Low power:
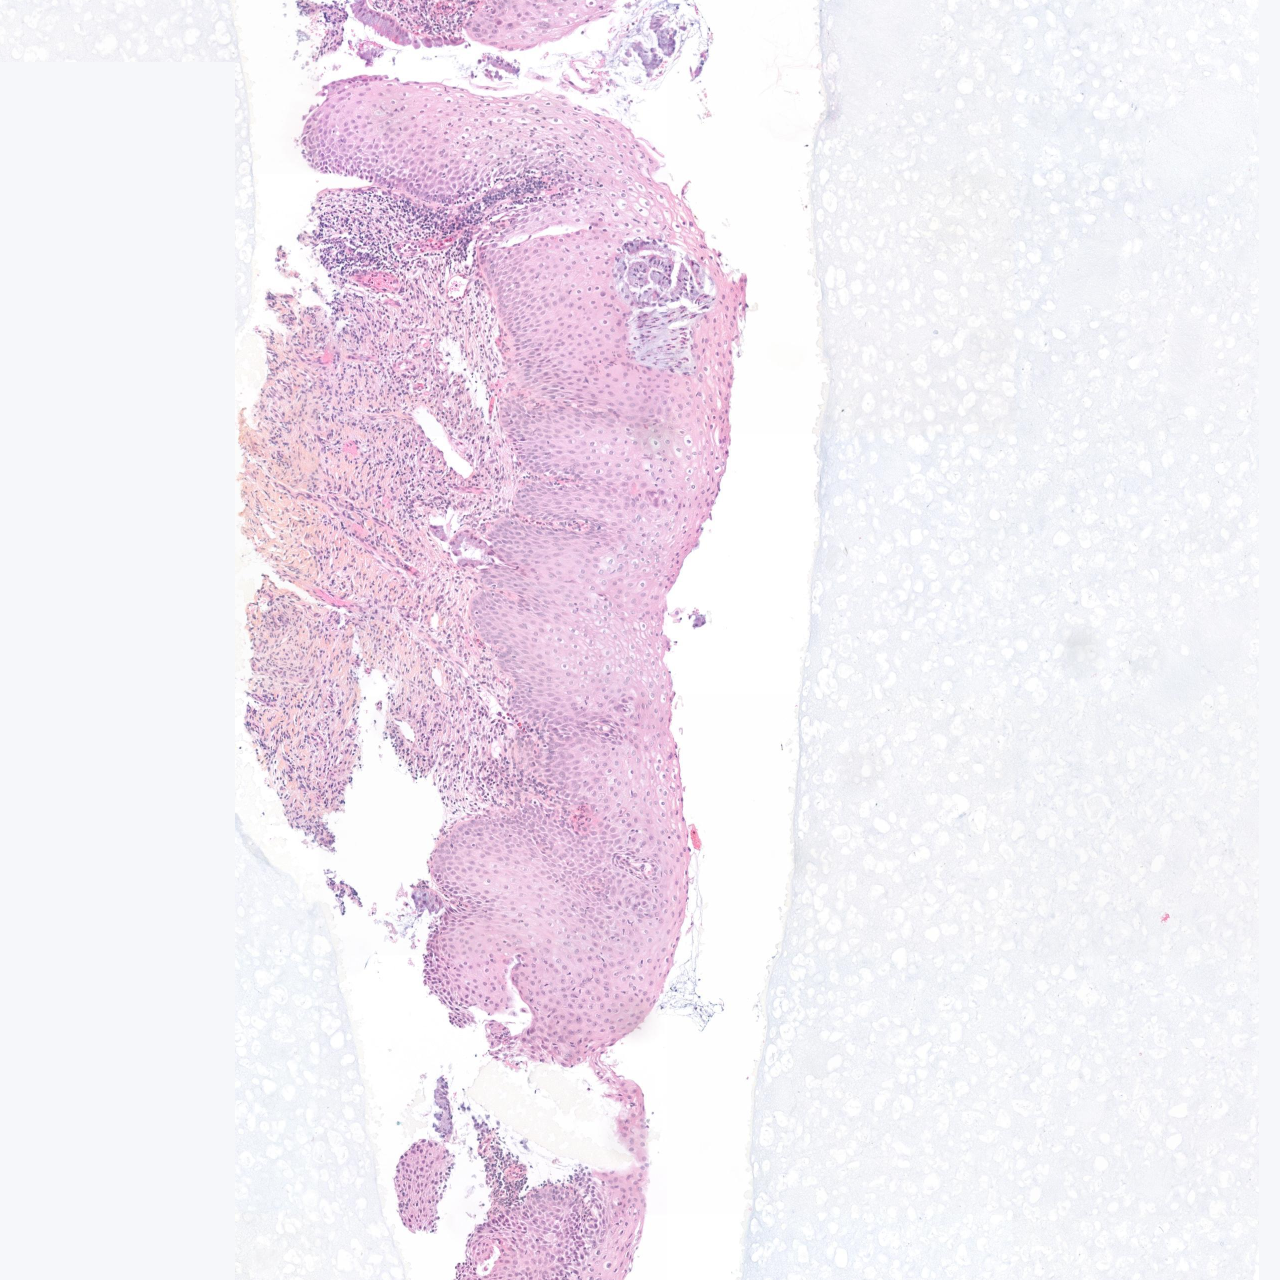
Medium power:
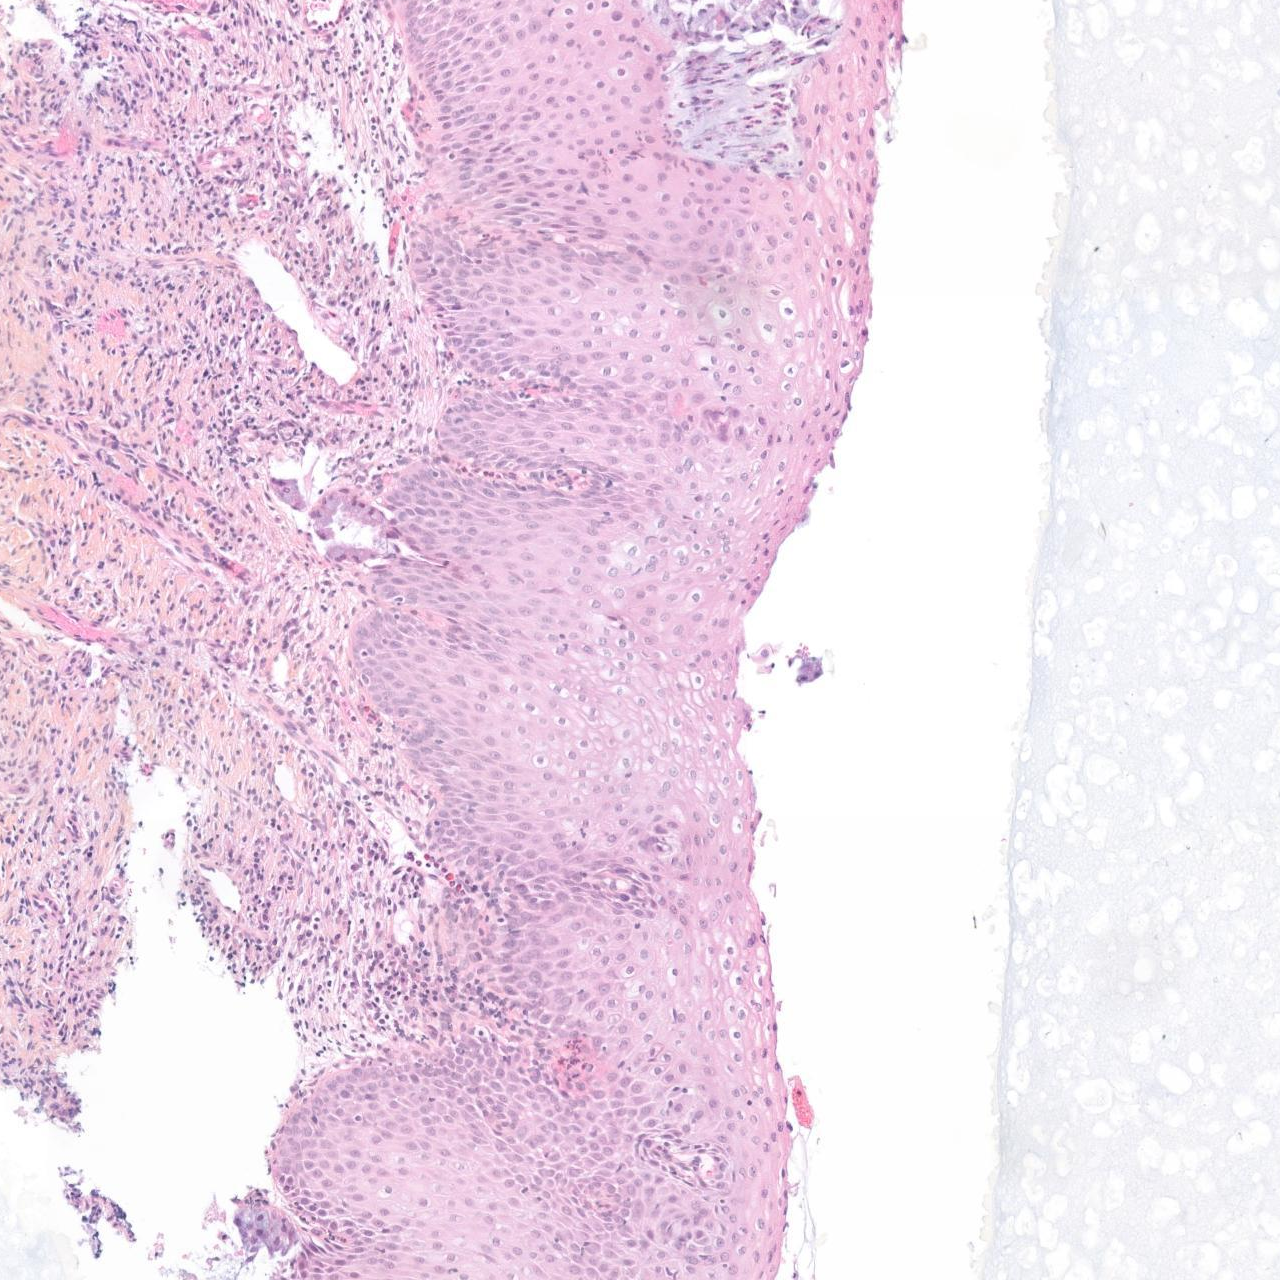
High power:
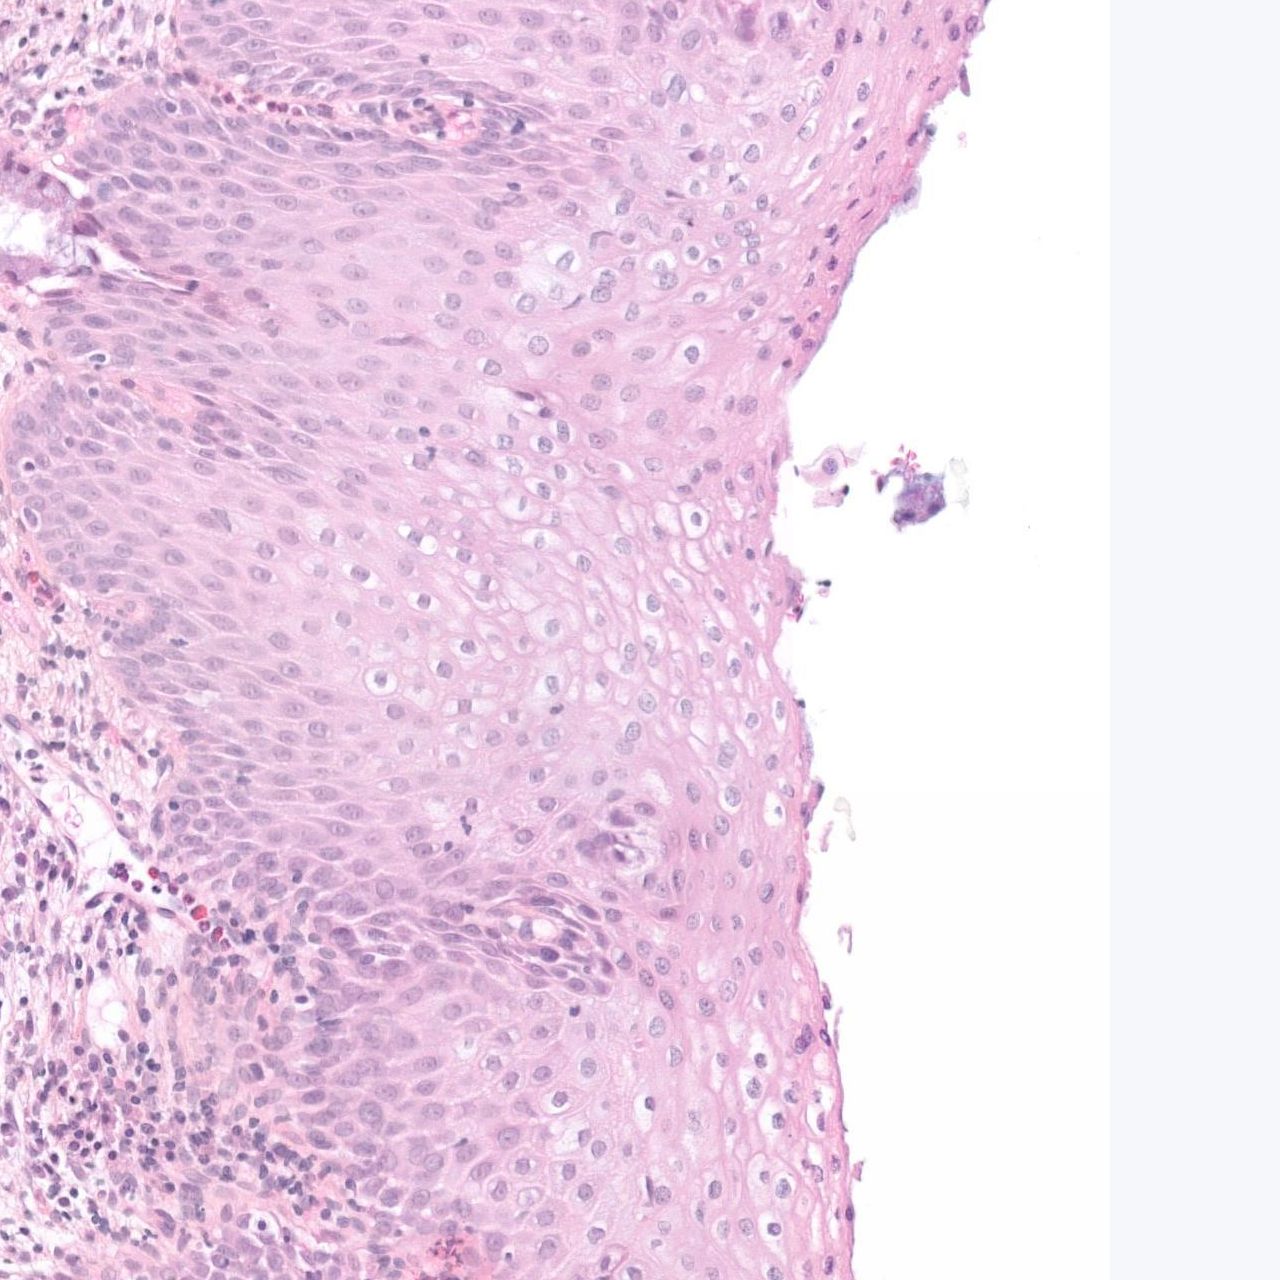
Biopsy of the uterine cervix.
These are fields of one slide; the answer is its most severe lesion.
Most severe finding on the slide: LSIL (low-grade squamous intraepithelial lesion).